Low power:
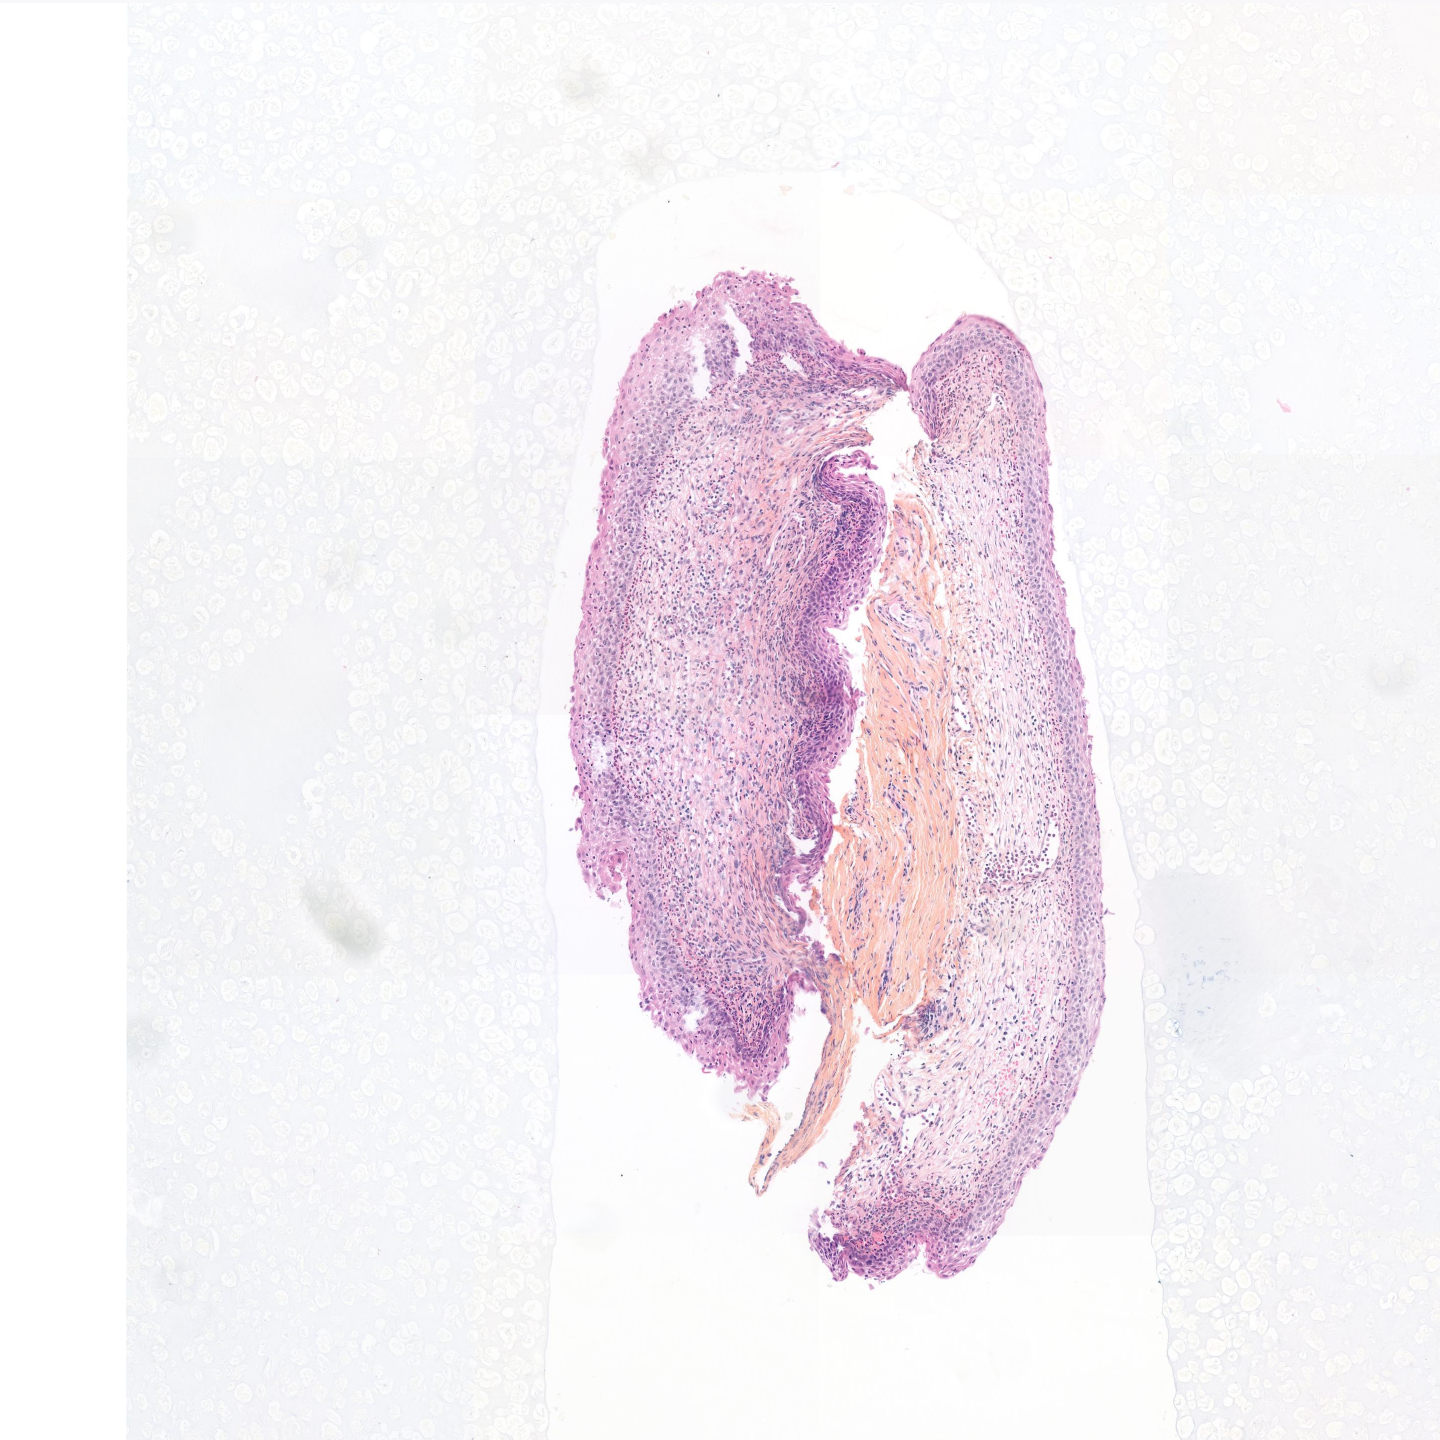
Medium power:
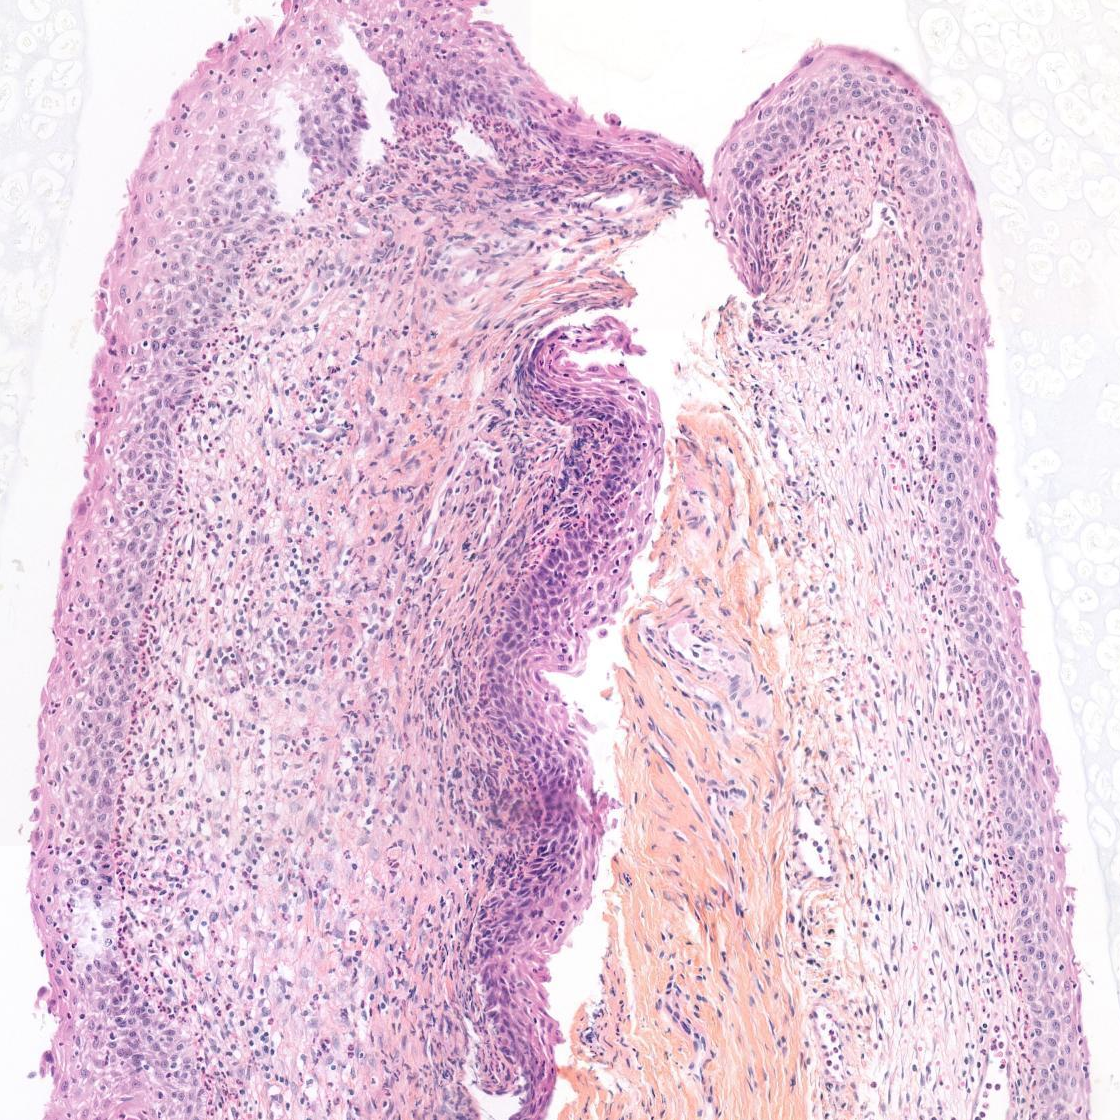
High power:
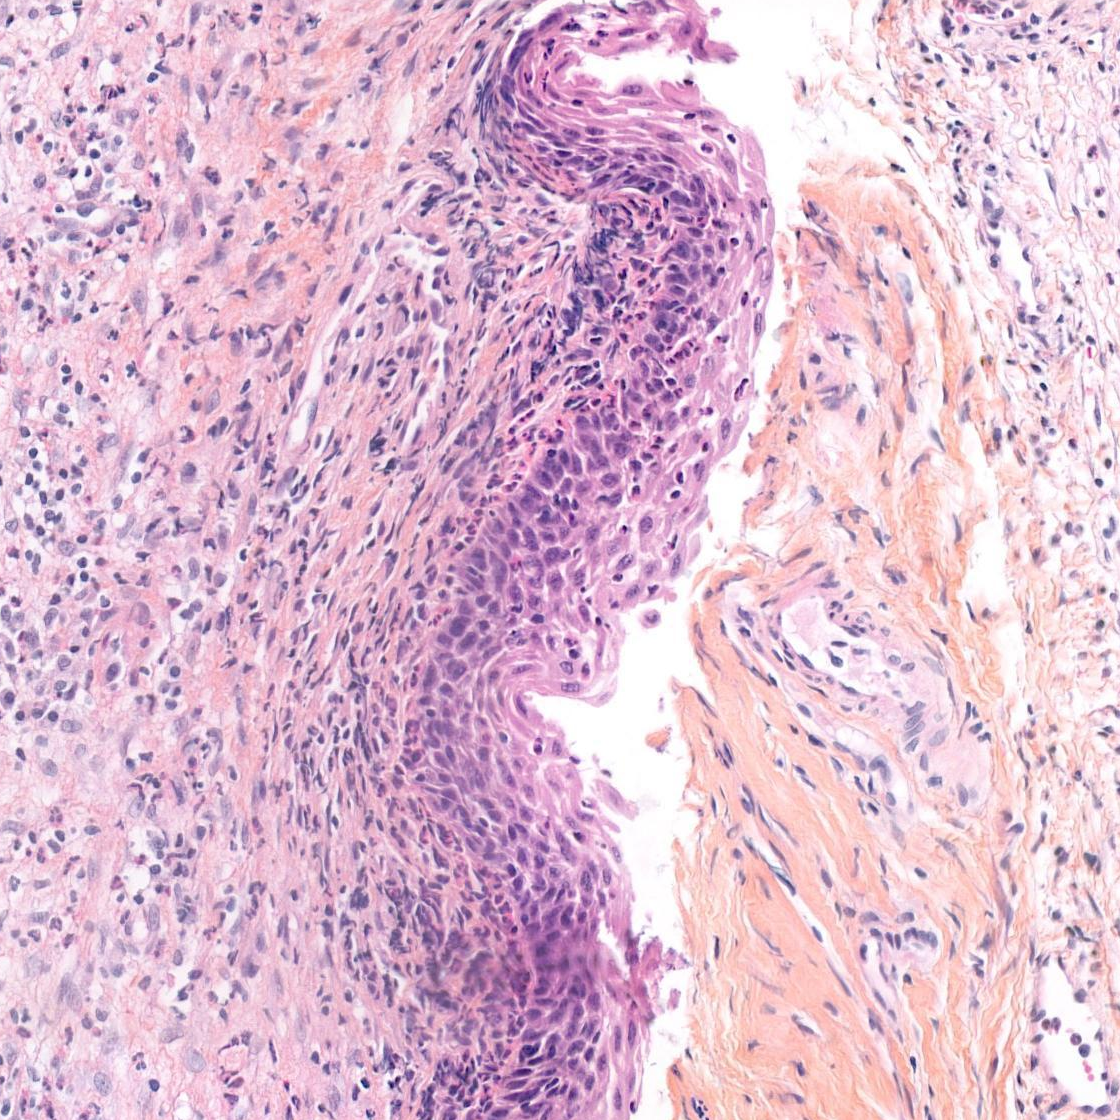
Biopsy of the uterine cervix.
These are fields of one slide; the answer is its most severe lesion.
Most severe finding on the slide: HSIL (high-grade squamous intraepithelial lesion).